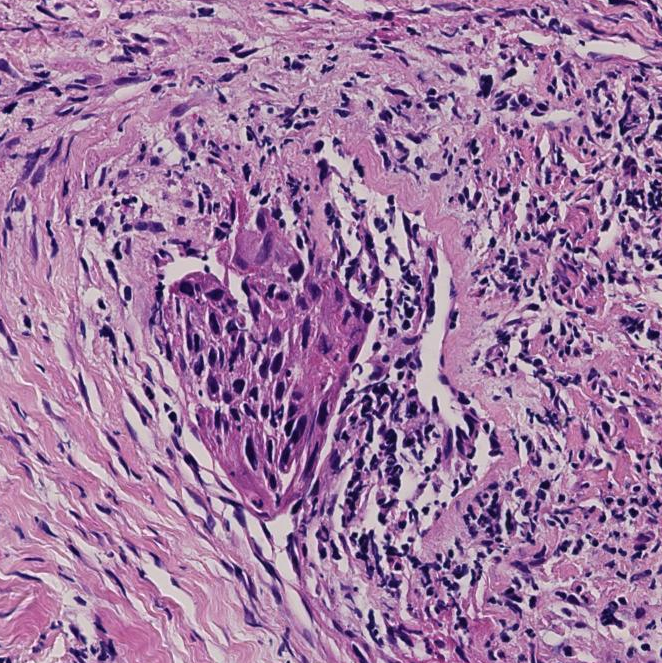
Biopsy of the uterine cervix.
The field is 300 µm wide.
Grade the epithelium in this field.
Invasive squamous carcinoma.